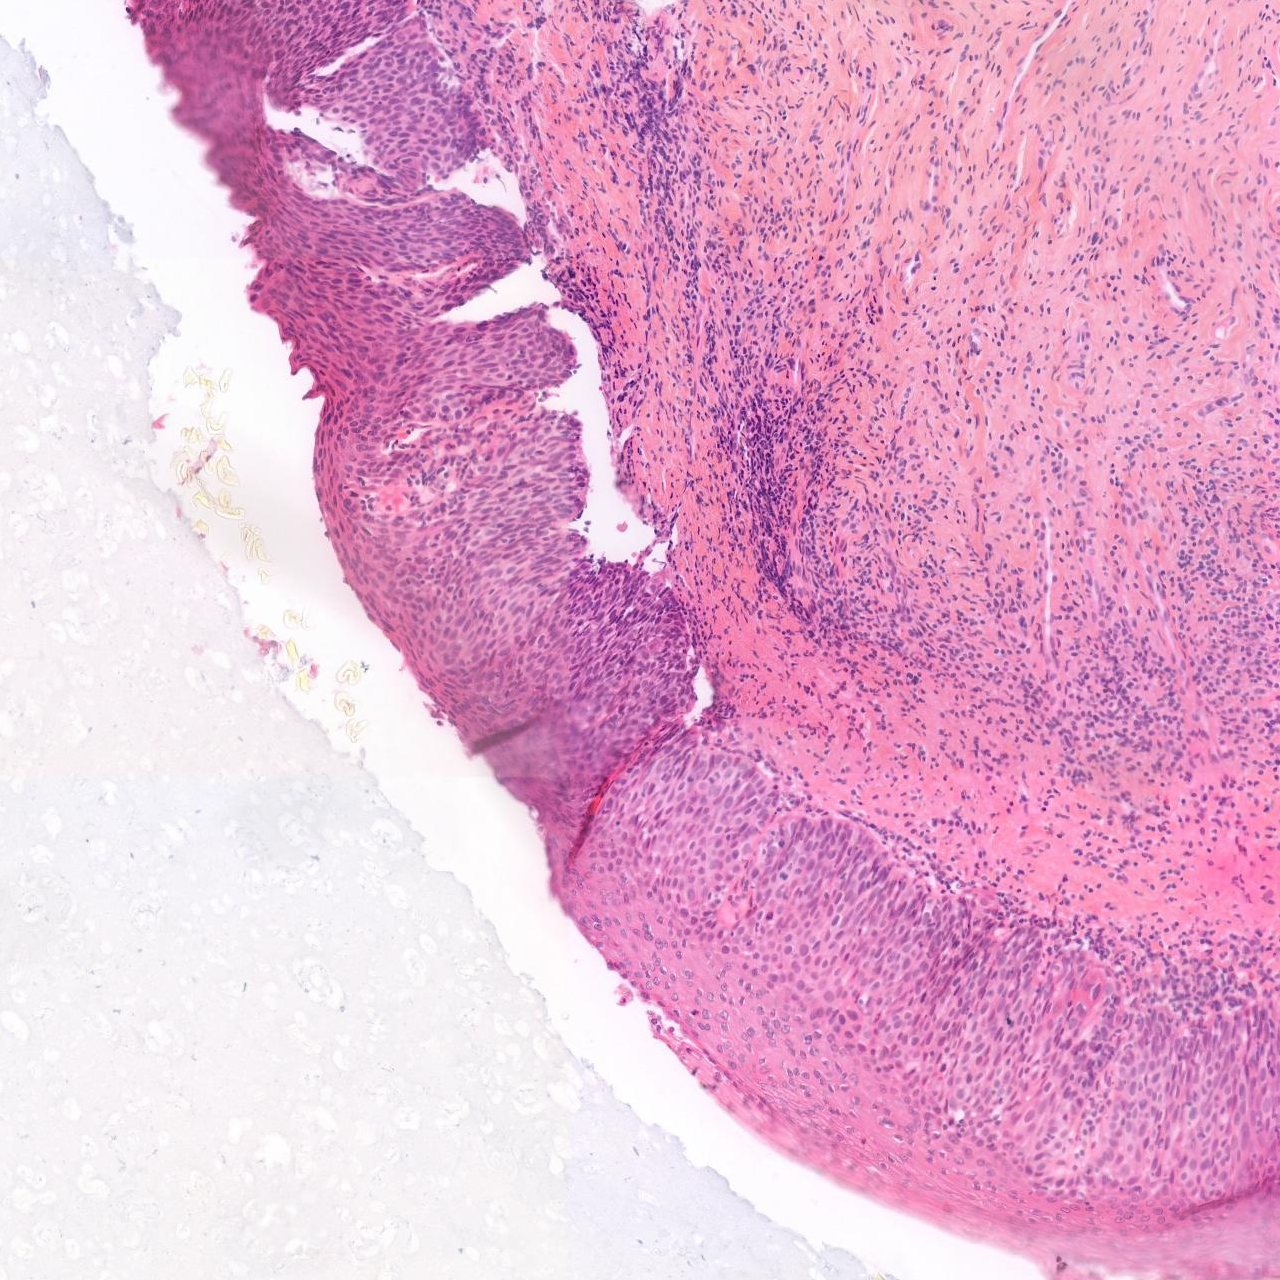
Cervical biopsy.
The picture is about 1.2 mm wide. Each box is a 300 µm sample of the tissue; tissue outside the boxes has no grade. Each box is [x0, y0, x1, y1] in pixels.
HSIL (high-grade squamous intraepithelial lesion): [295, 332, 604, 641]; [661, 797, 970, 1106]